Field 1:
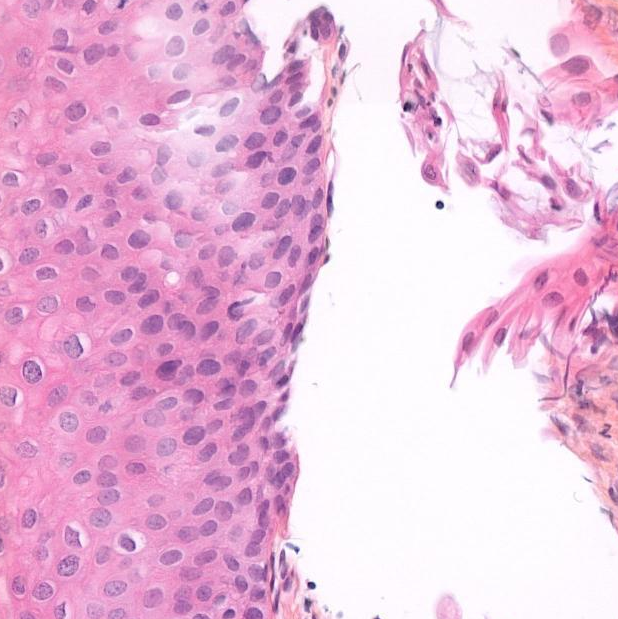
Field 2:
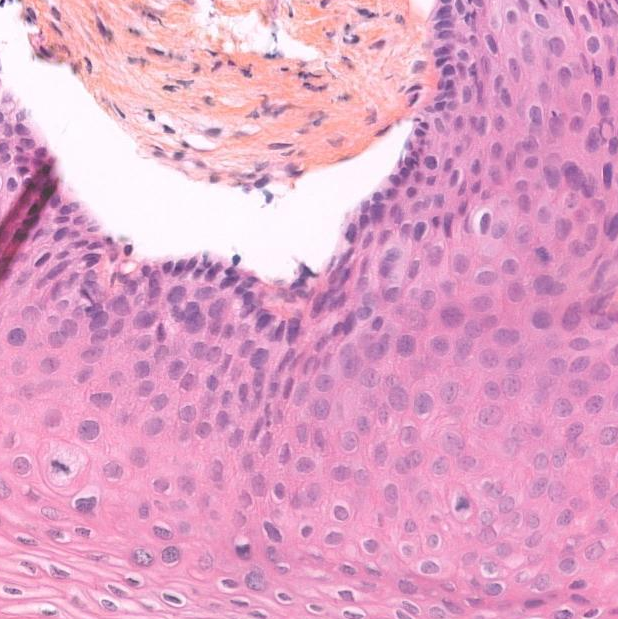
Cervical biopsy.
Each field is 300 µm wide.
Field 1: low-grade squamous intraepithelial lesion.
Field 2: low-grade squamous intraepithelial lesion.